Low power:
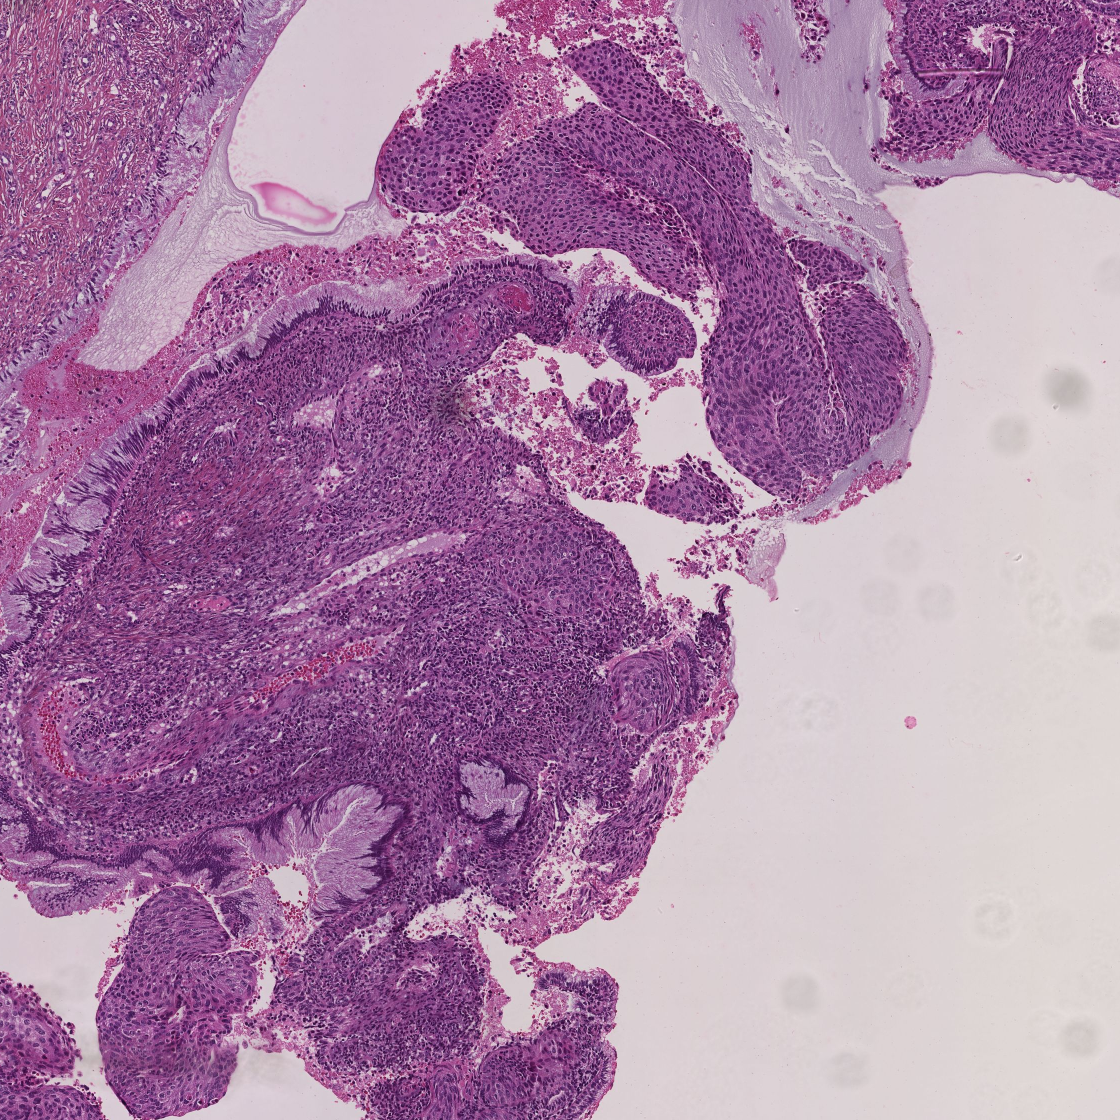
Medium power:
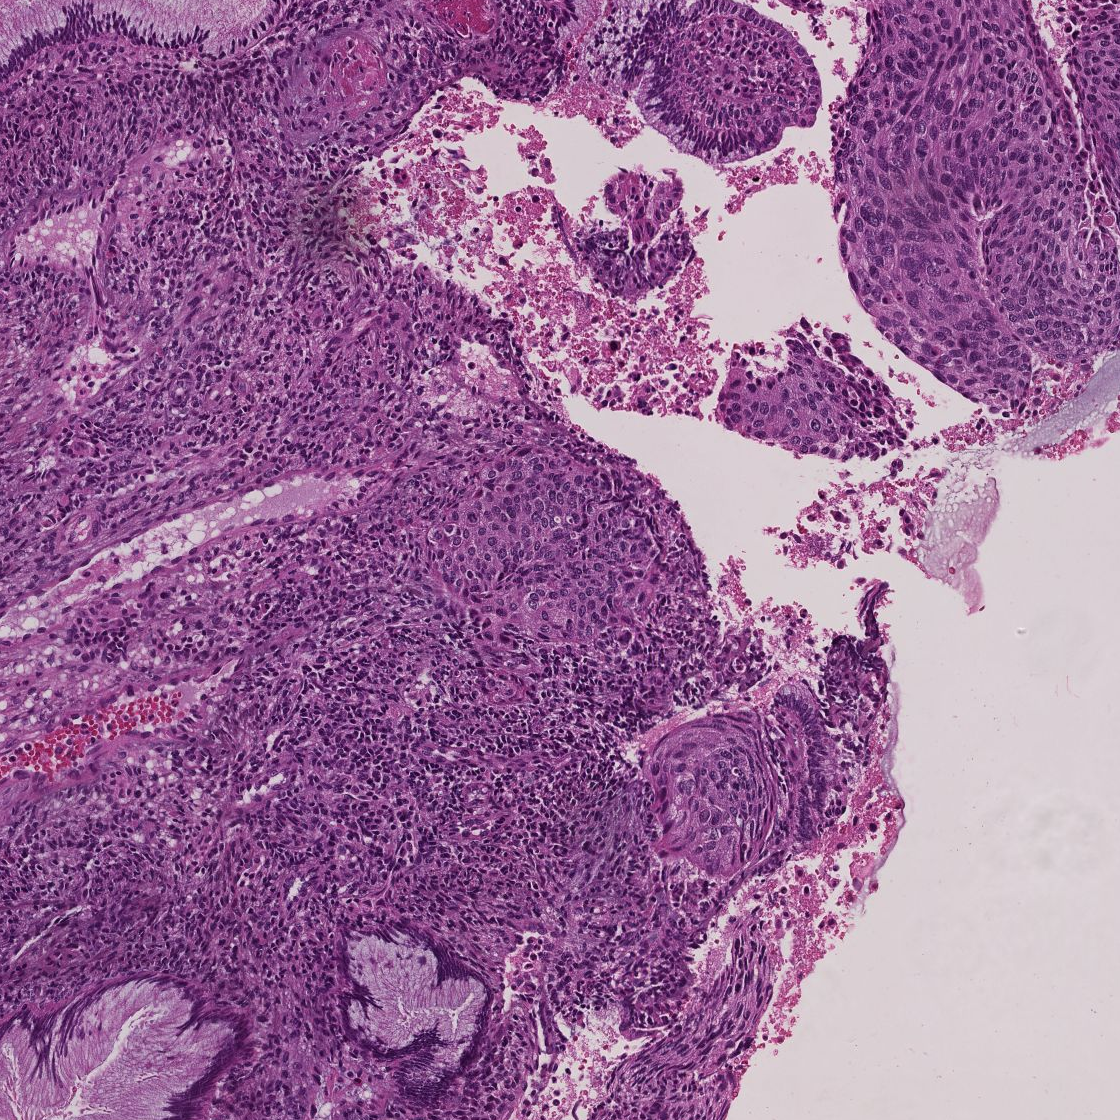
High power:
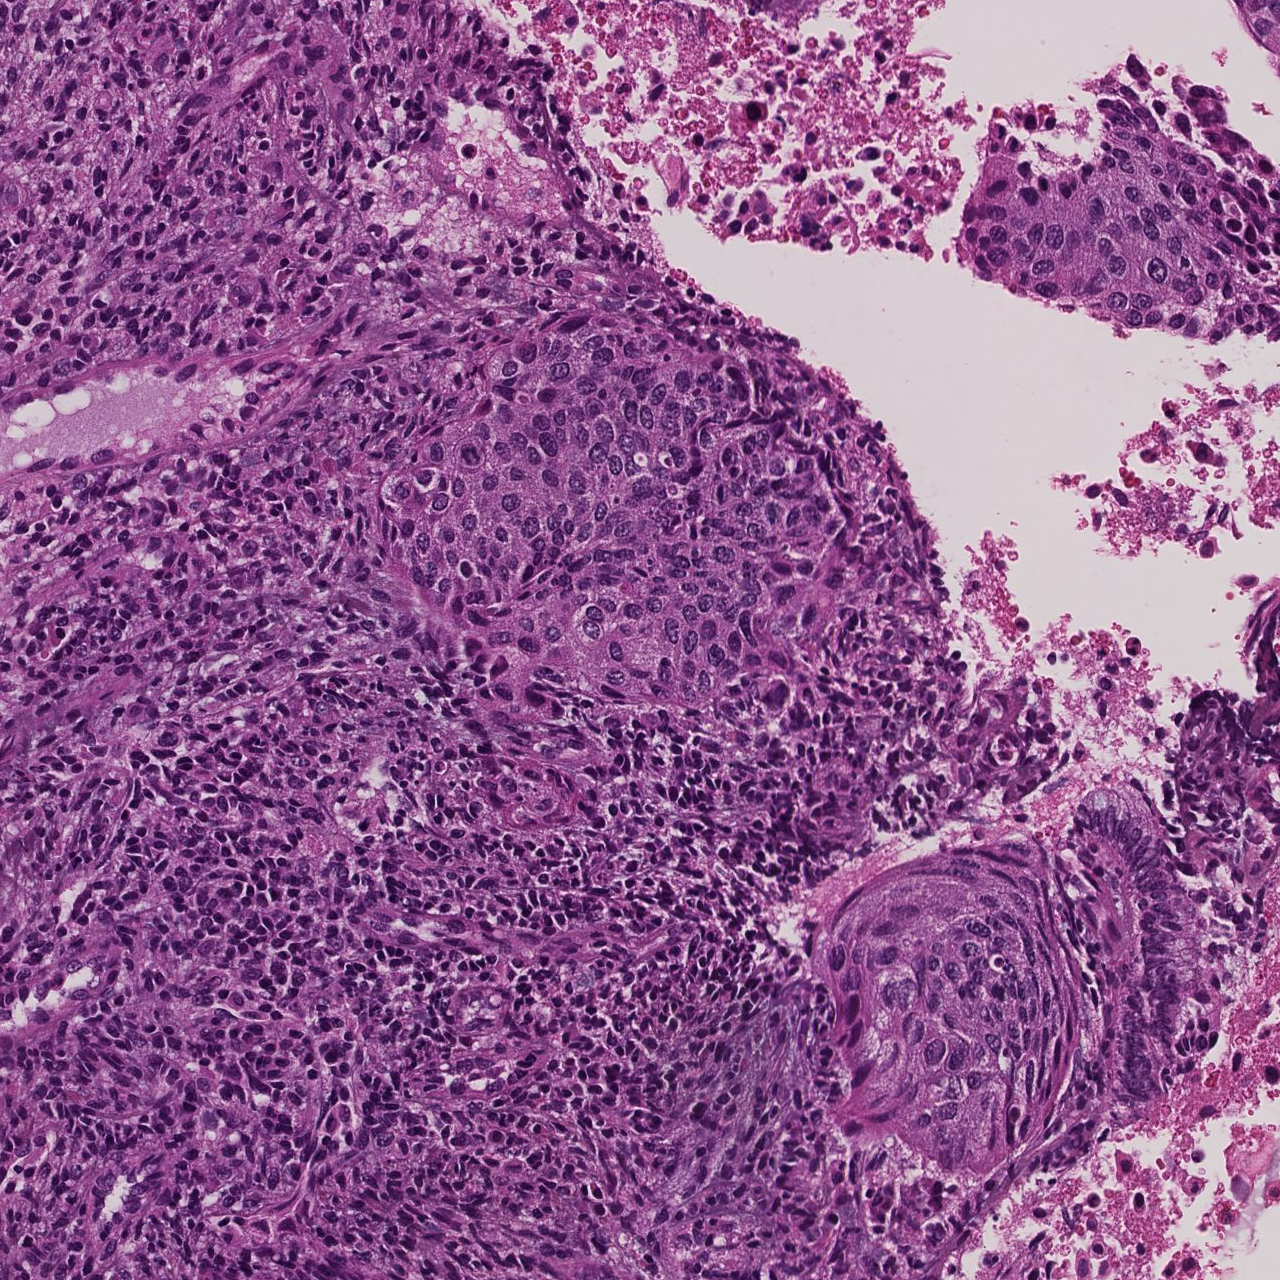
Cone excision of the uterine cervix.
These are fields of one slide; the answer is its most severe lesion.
Most severe finding on the slide: invasive cancer (squamous carcinoma).